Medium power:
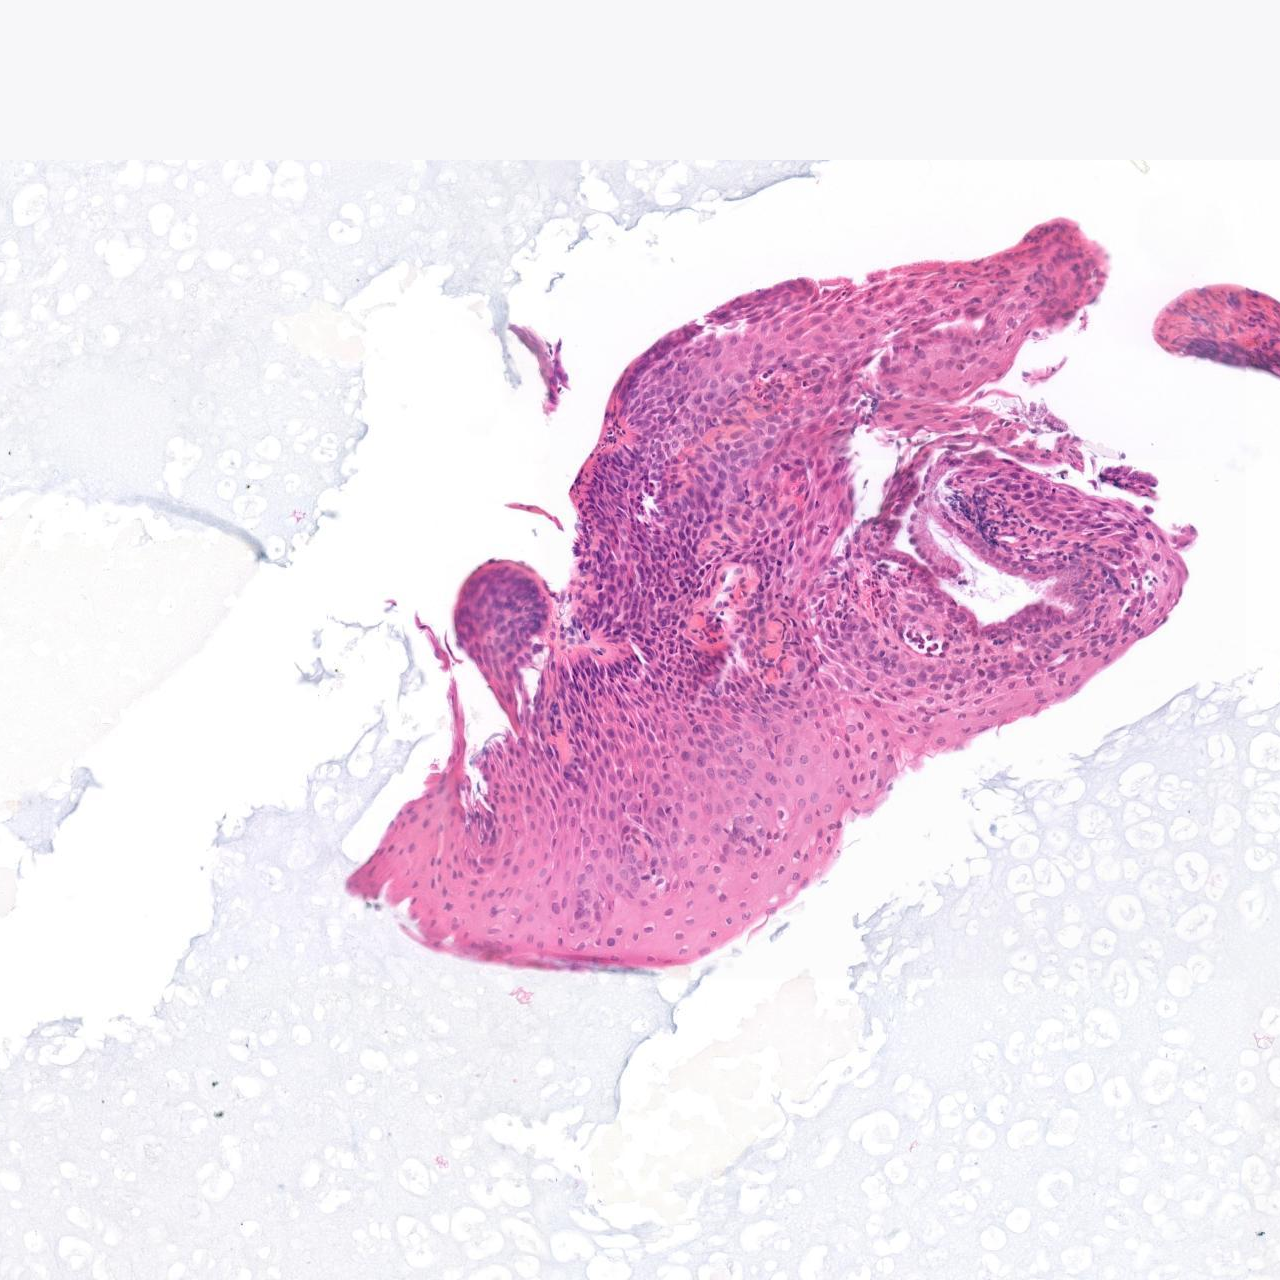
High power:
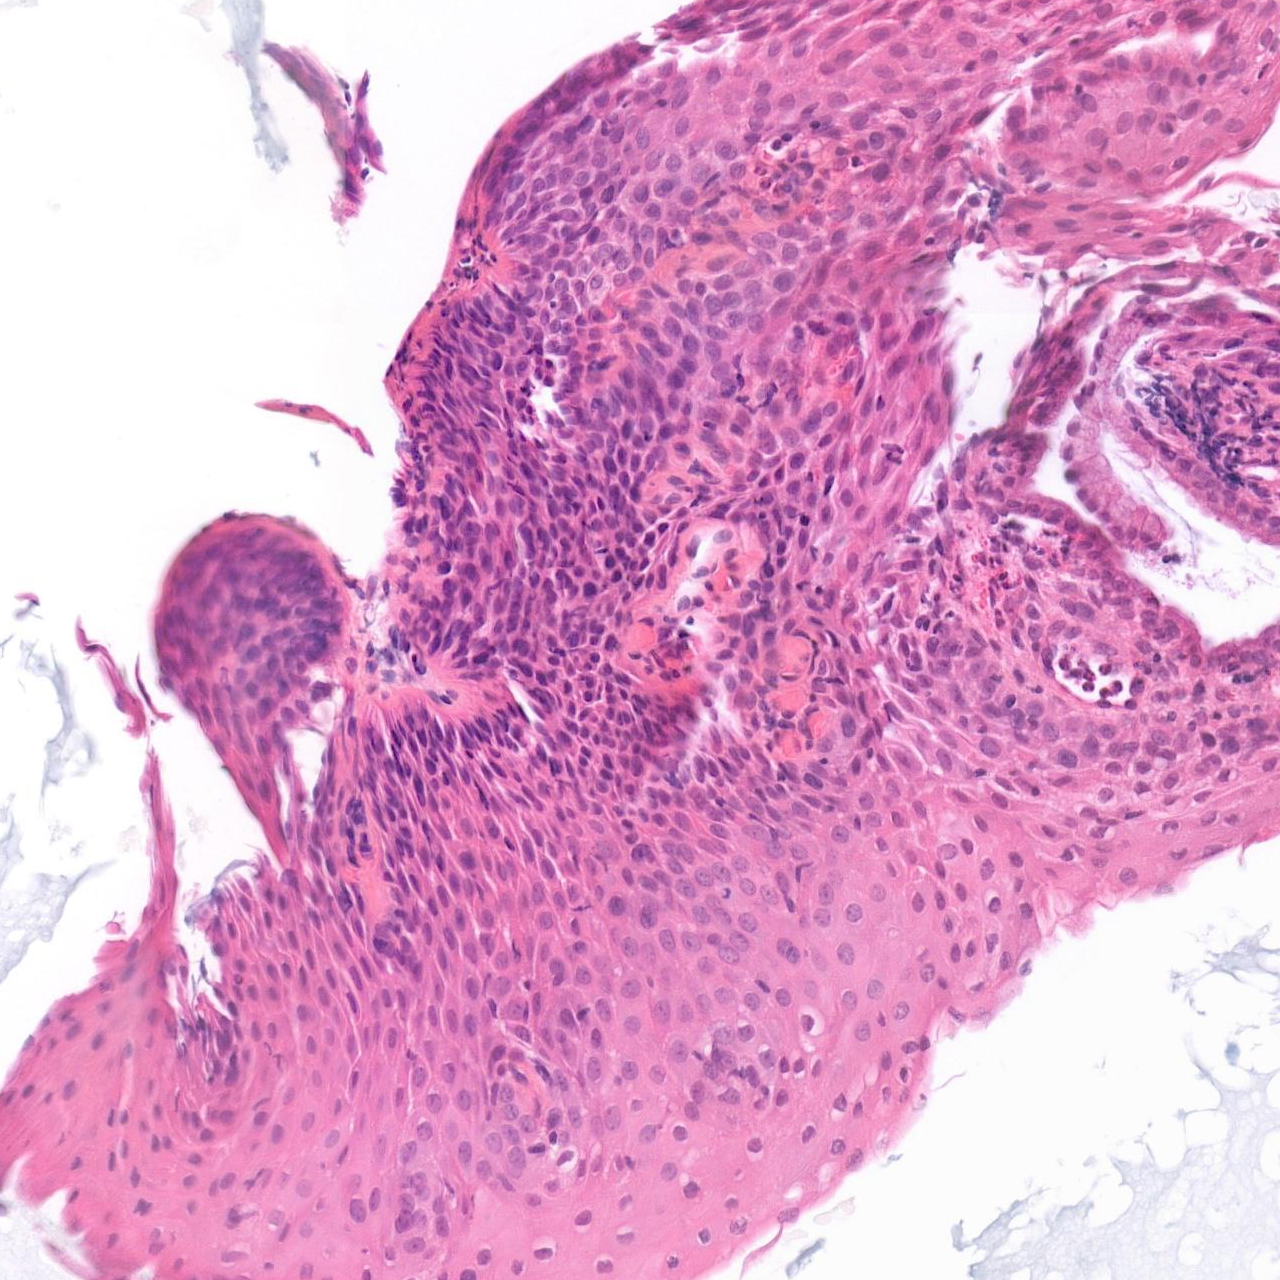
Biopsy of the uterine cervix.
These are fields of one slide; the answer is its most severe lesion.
Benign (normal or subnormal).